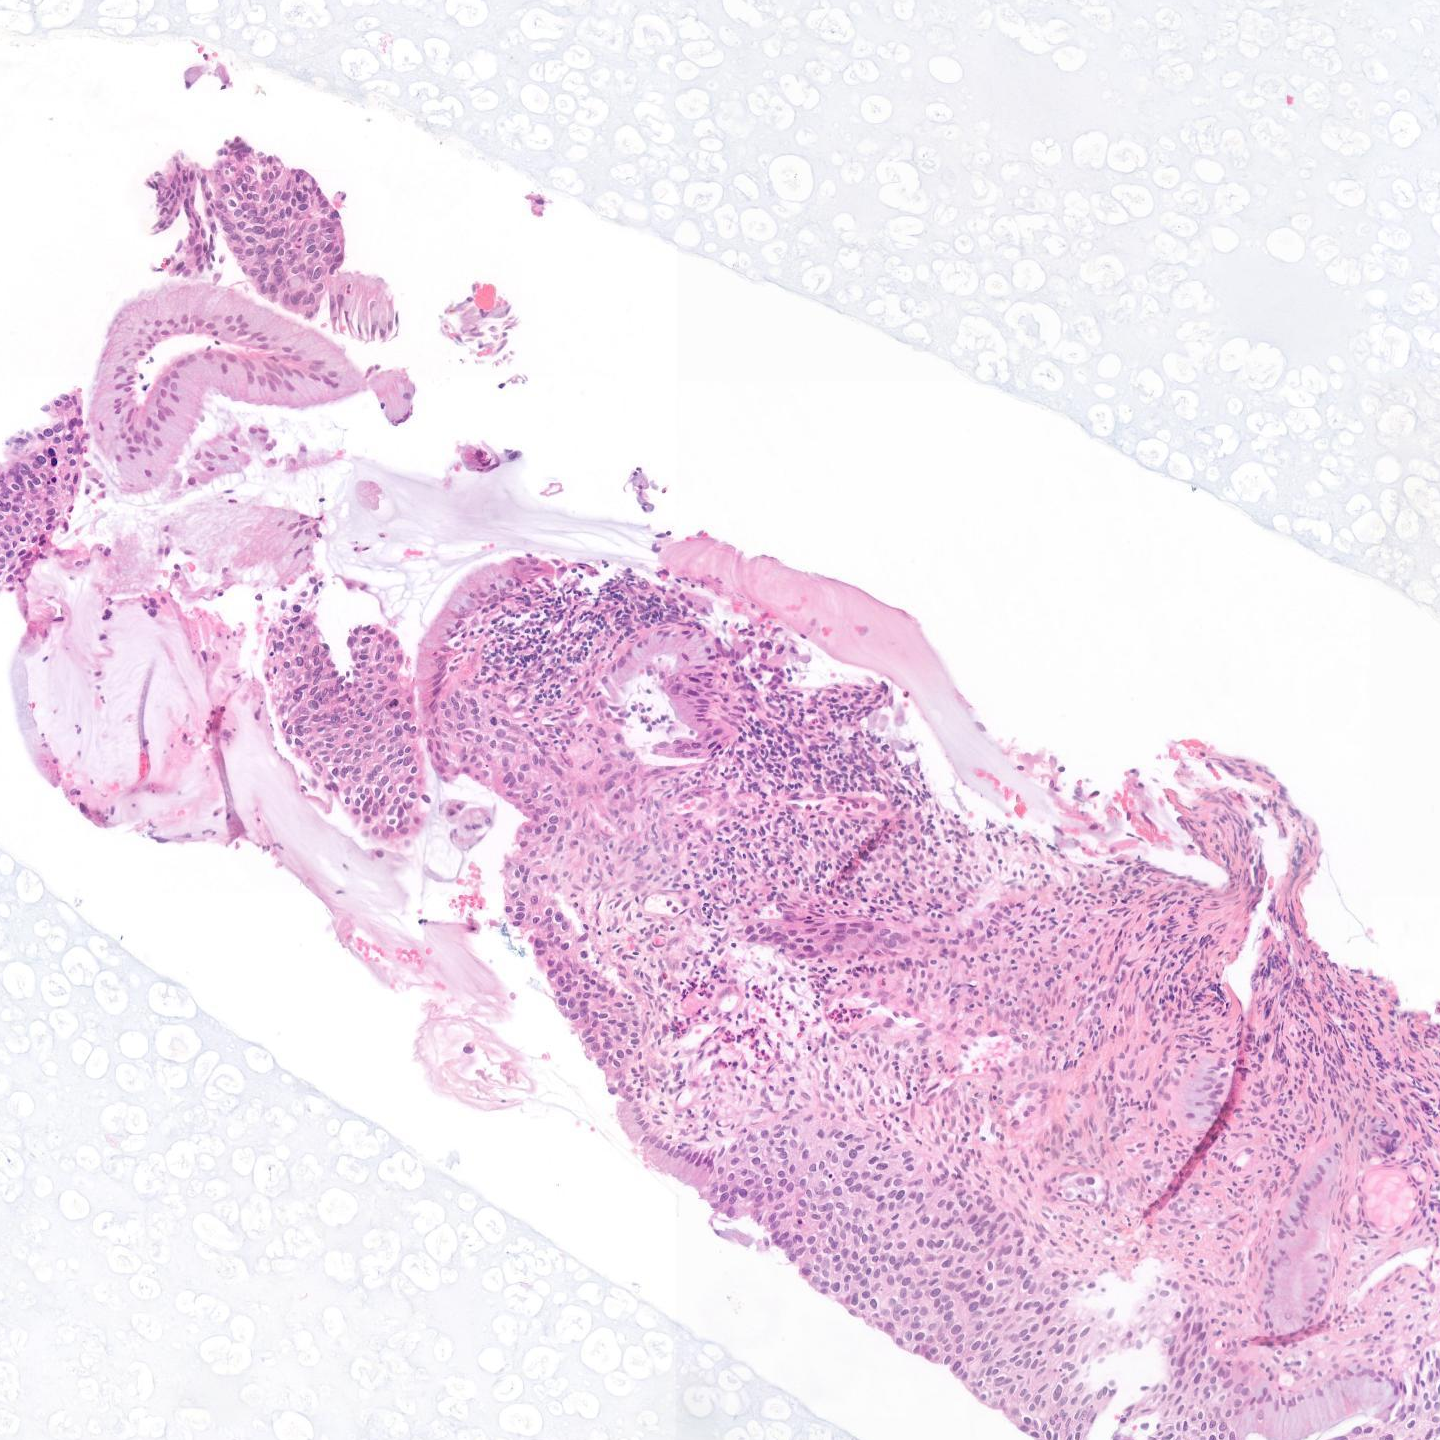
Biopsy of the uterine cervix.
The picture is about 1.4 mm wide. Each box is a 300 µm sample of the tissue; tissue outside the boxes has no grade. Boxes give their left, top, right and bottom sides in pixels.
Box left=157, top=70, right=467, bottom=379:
HSIL (high-grade squamous intraepithelial lesion).
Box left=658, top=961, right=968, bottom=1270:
HSIL (high-grade squamous intraepithelial lesion).
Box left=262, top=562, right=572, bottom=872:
HSIL (high-grade squamous intraepithelial lesion).
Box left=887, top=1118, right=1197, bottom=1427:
HSIL (high-grade squamous intraepithelial lesion).
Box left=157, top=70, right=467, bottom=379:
HSIL (high-grade squamous intraepithelial lesion).